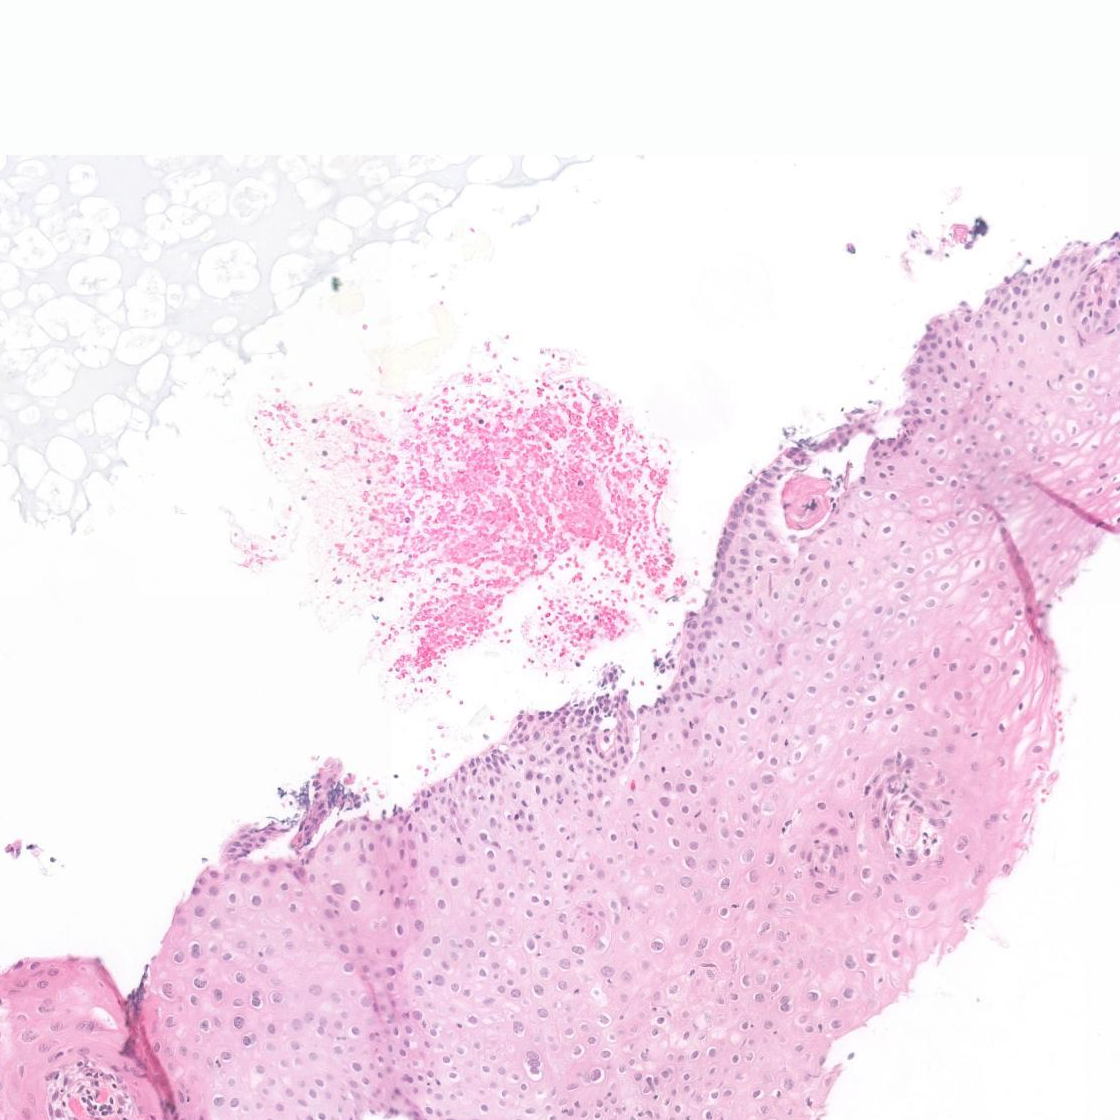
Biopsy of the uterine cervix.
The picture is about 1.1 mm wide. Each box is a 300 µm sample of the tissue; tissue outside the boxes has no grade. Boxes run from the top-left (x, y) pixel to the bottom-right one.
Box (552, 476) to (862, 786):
Low-grade squamous intraepithelial lesion.